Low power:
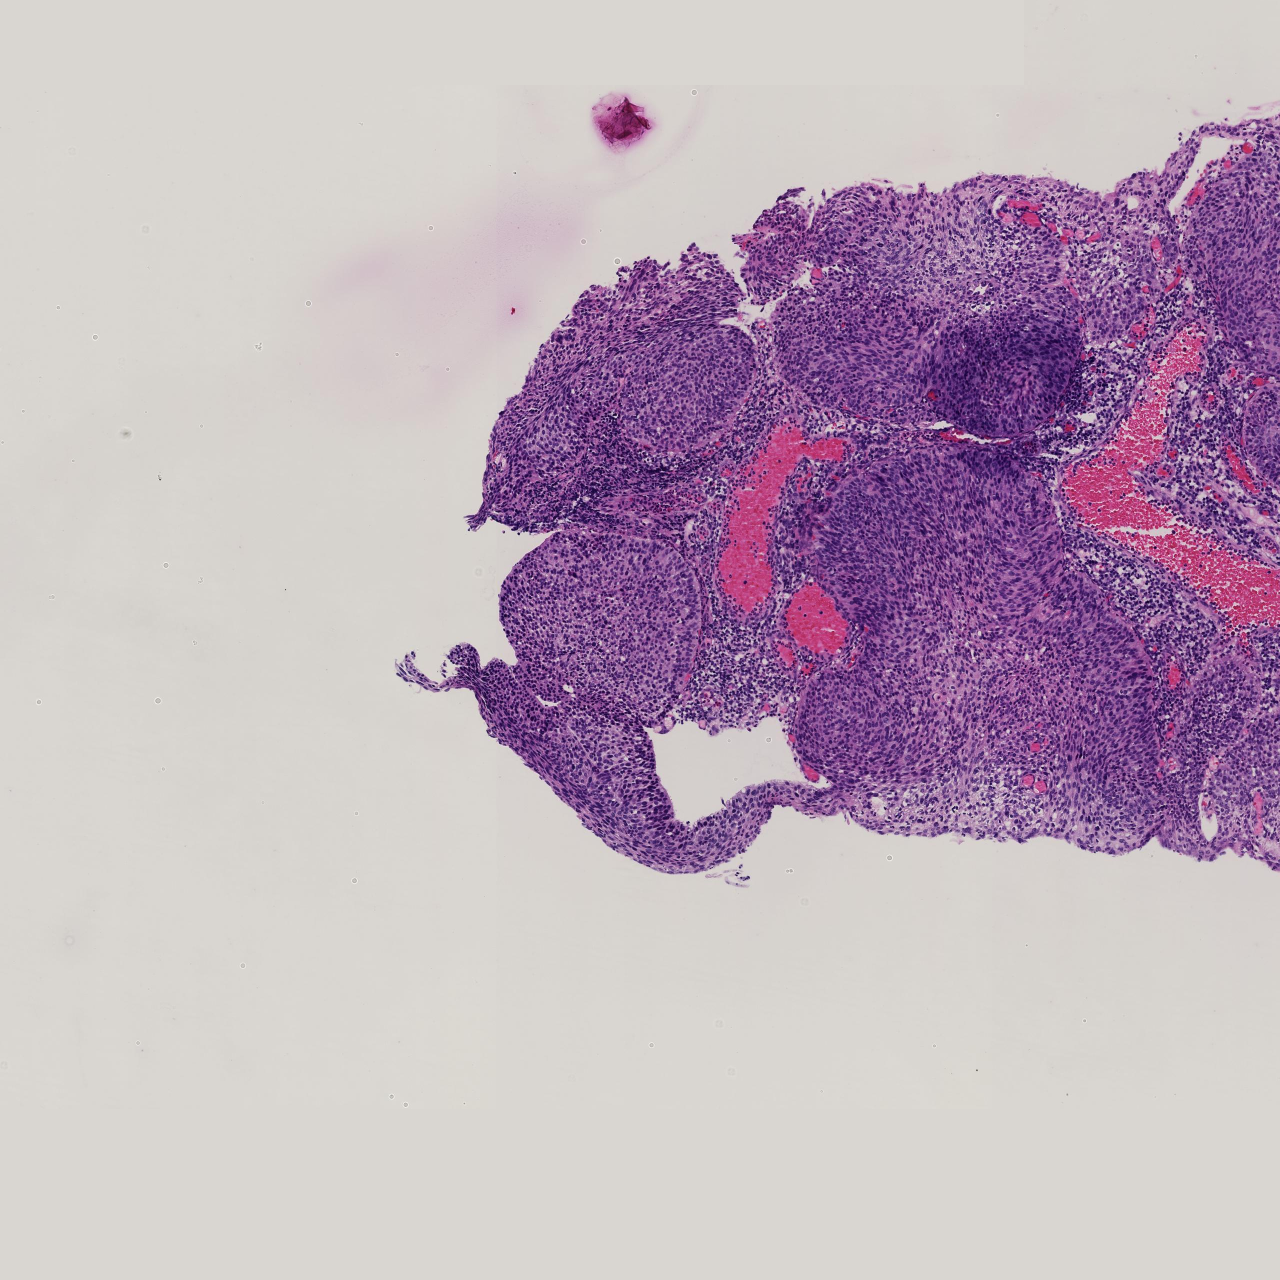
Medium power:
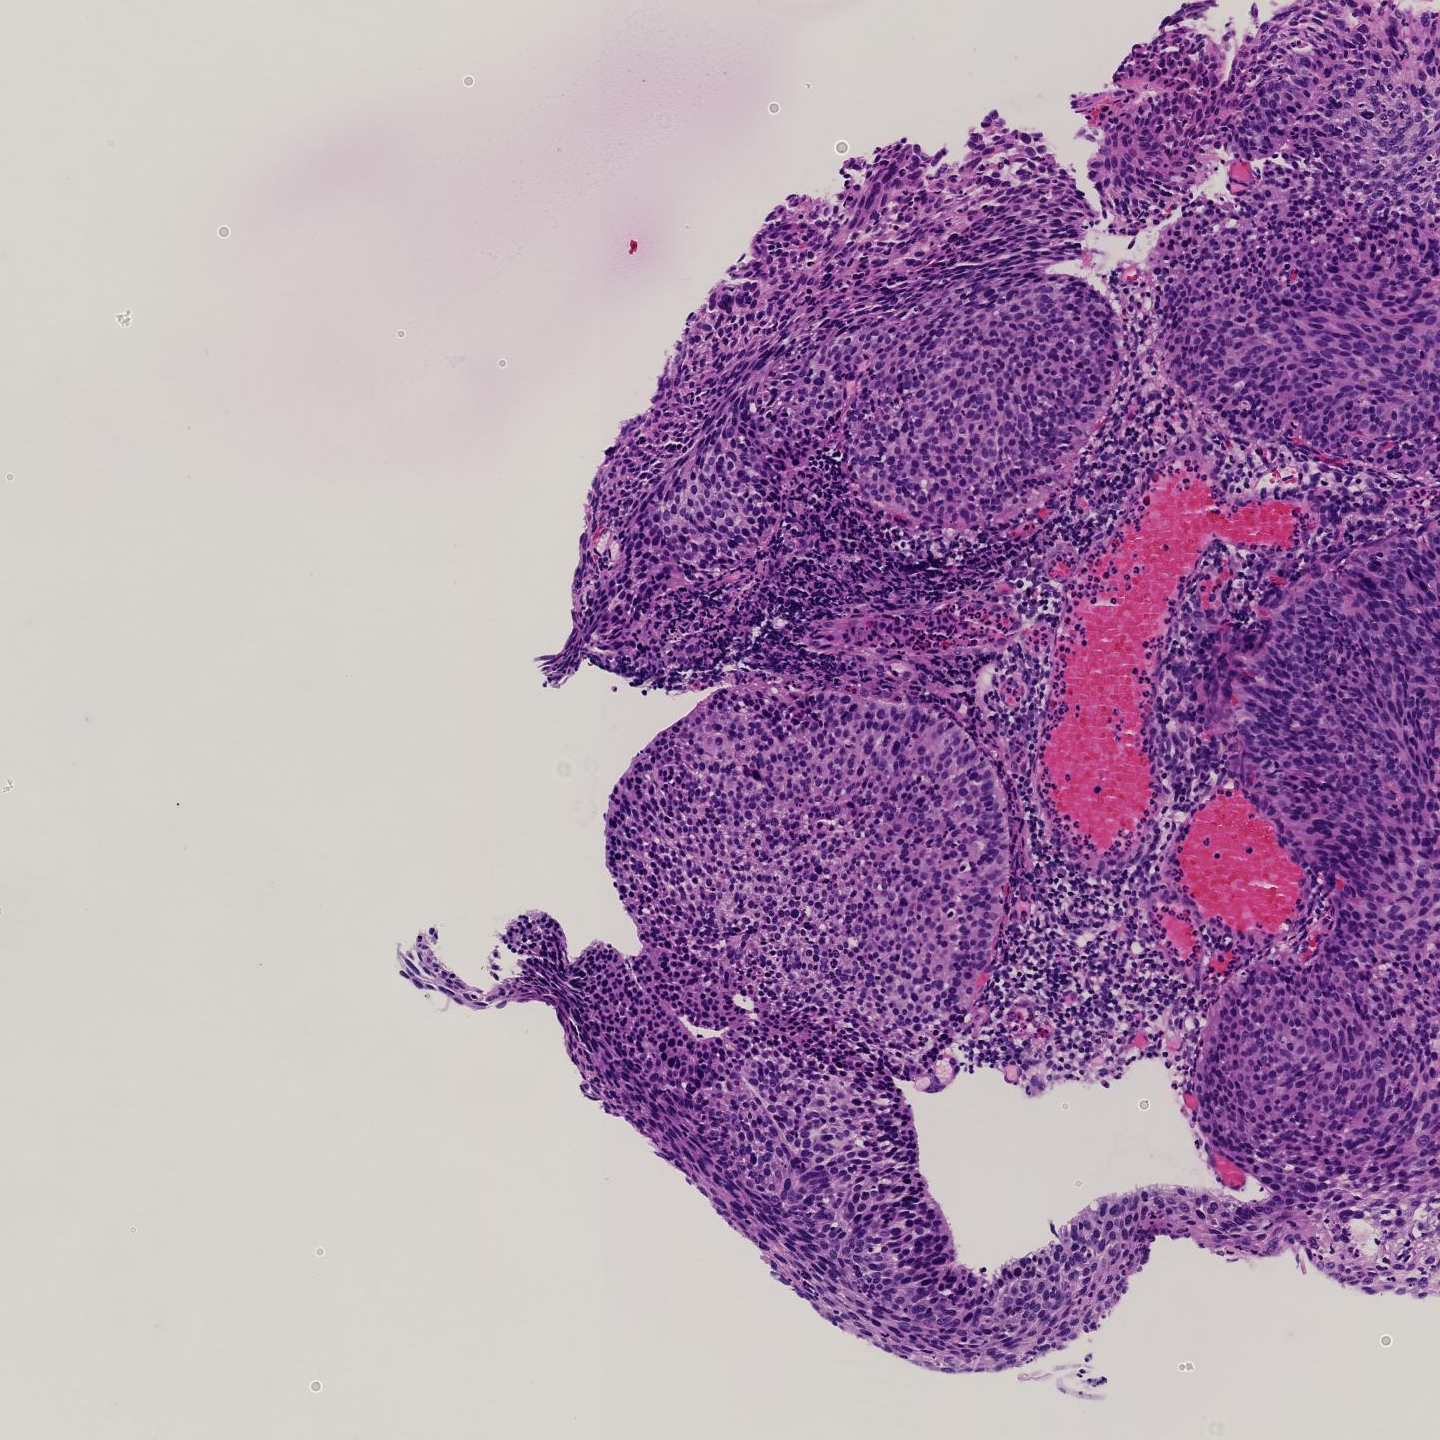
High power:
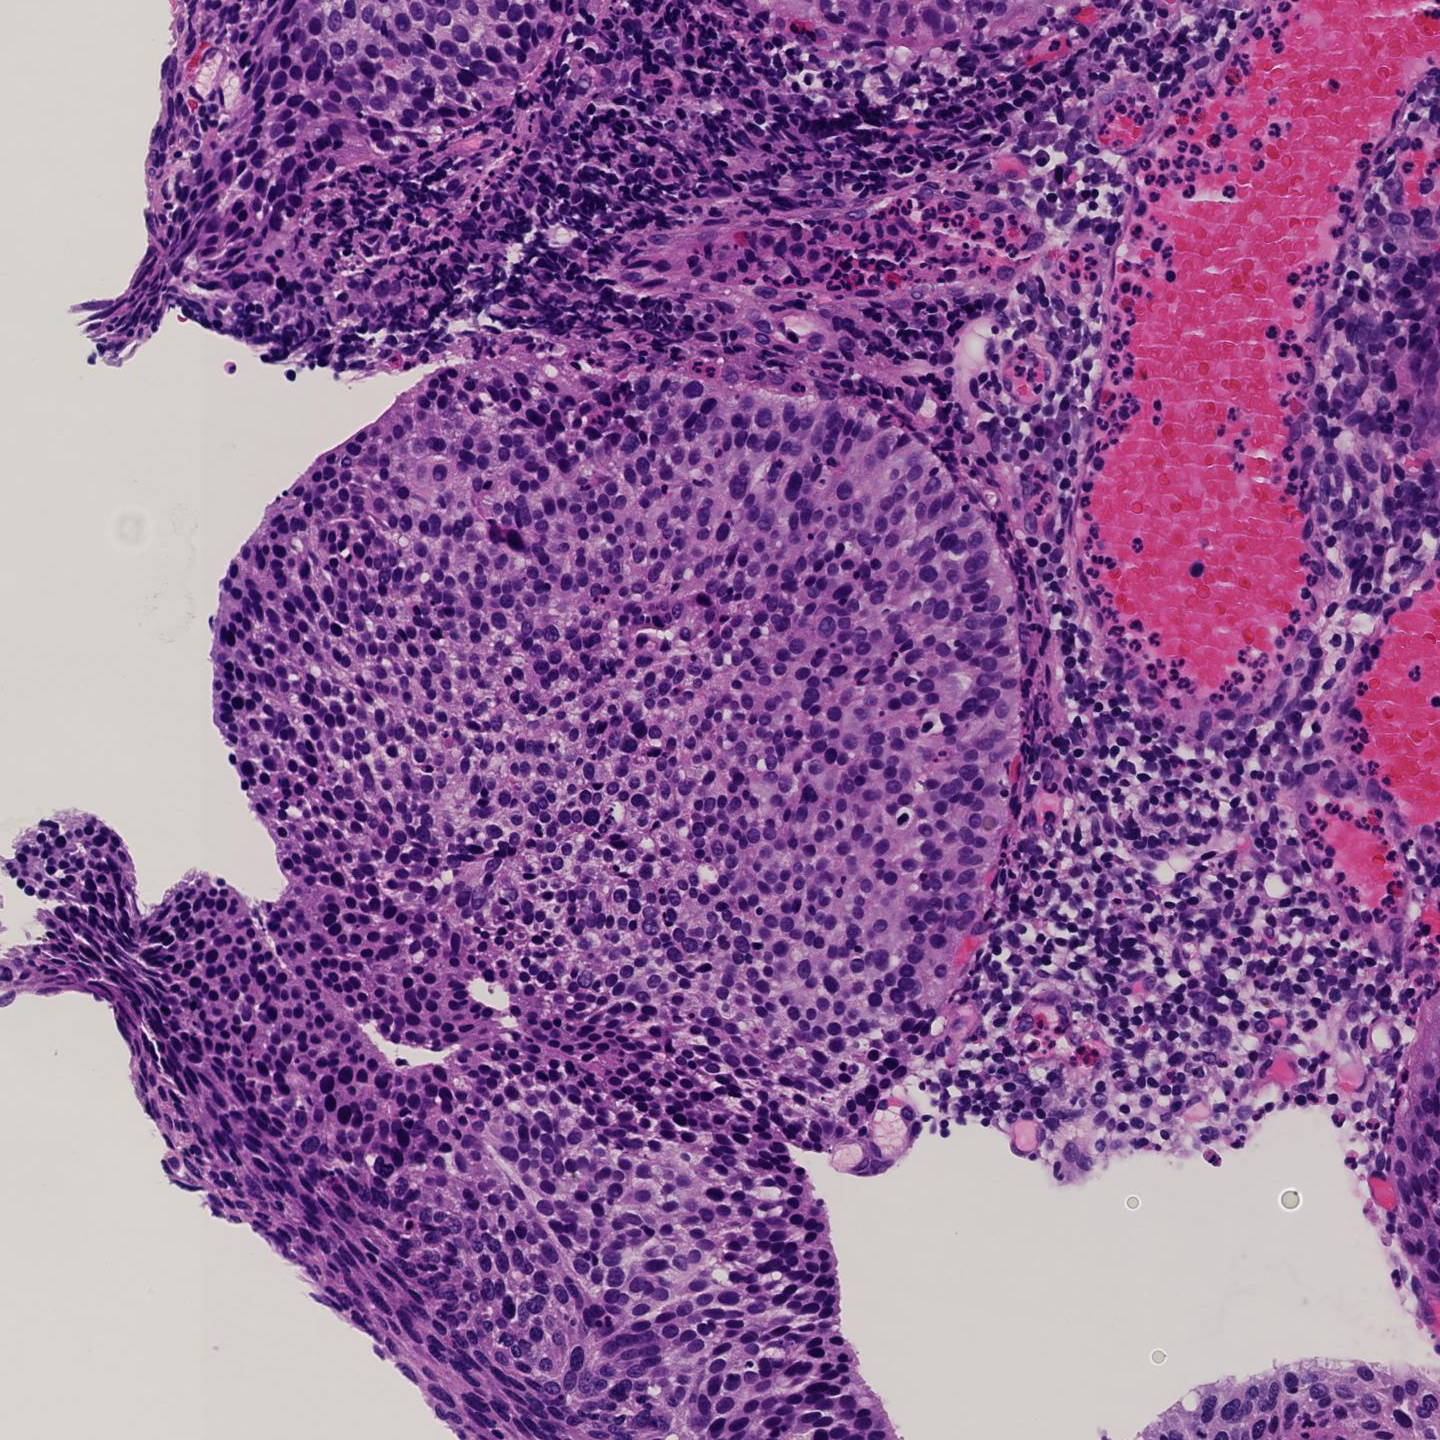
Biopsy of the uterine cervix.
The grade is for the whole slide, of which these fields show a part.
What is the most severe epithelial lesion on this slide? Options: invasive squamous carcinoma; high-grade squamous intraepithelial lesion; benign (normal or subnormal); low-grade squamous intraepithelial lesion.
High-grade squamous intraepithelial lesion.